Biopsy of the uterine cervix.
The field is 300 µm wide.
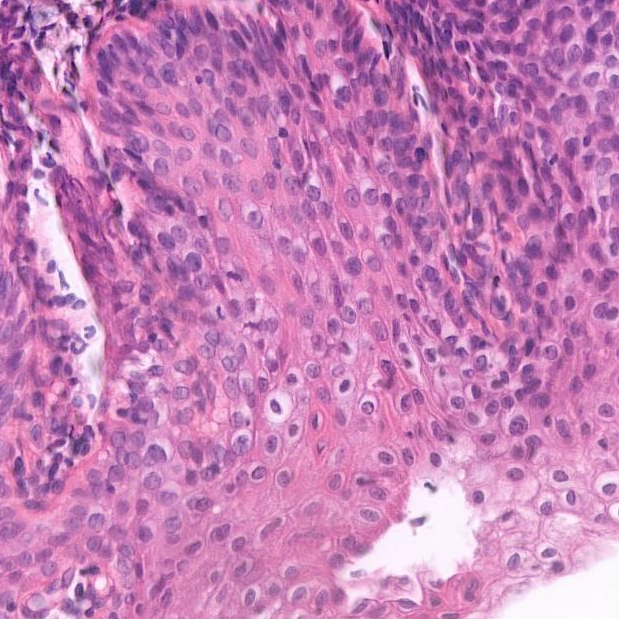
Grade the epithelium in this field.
LSIL (low-grade squamous intraepithelial lesion).